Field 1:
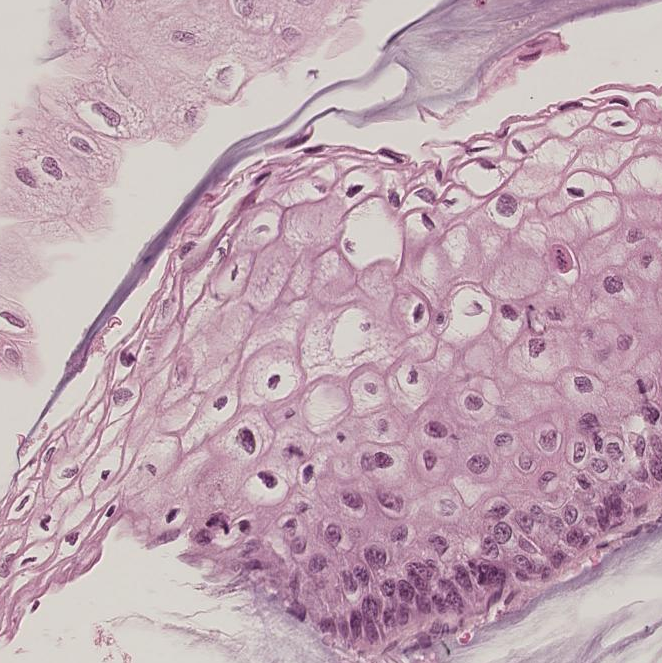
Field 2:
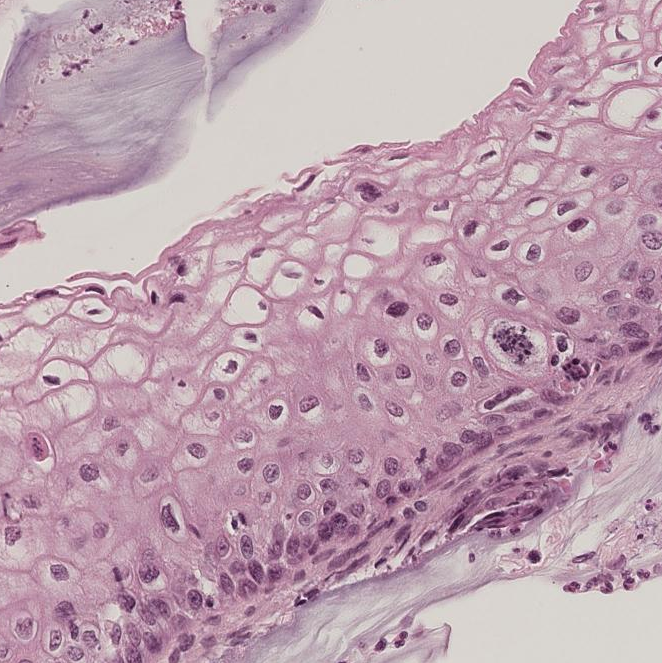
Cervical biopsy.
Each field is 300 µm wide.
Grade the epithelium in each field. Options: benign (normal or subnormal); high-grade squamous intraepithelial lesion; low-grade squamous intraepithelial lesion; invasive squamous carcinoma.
Field 1: low-grade squamous intraepithelial lesion.
Field 2: low-grade squamous intraepithelial lesion.